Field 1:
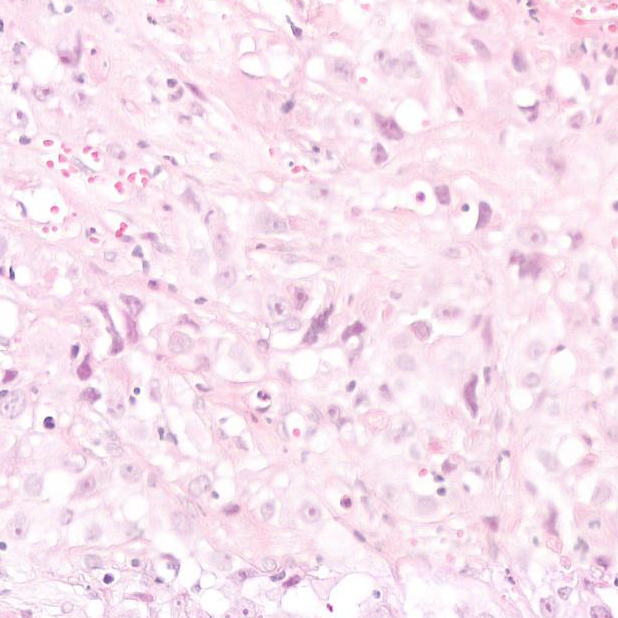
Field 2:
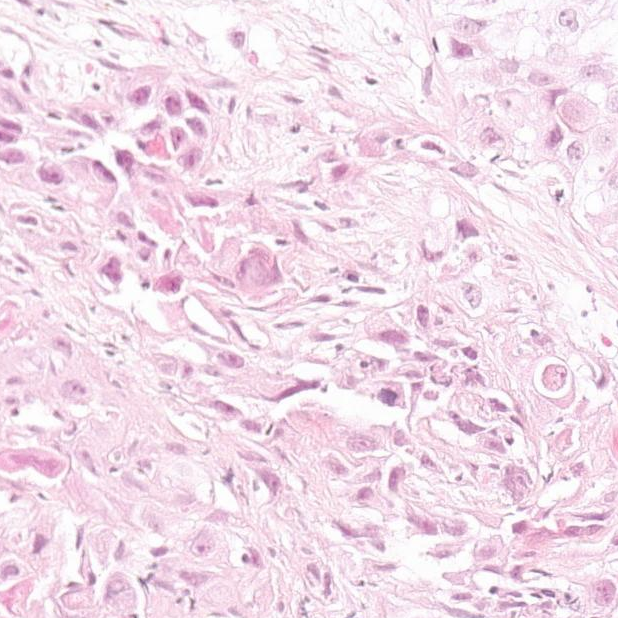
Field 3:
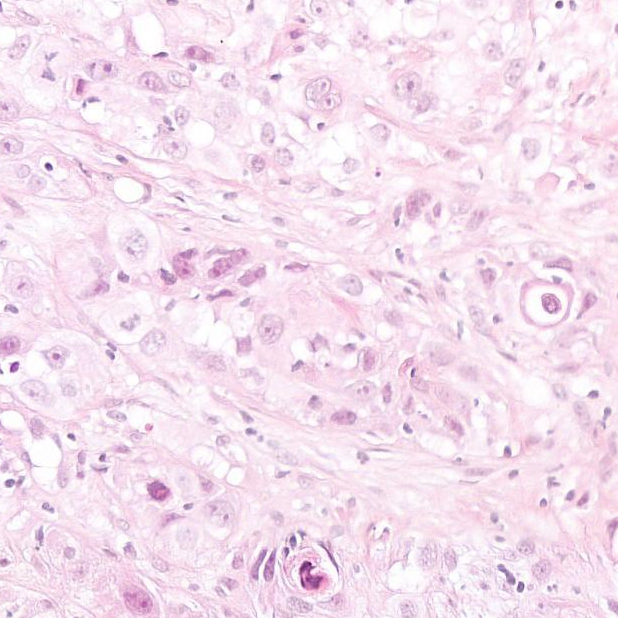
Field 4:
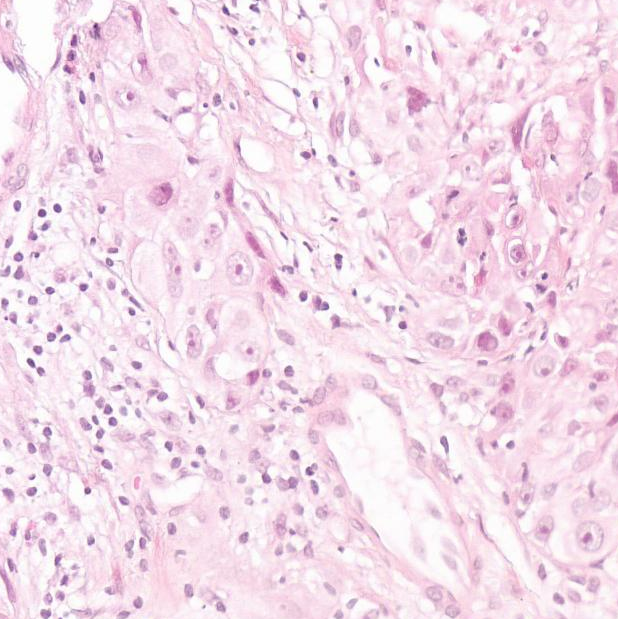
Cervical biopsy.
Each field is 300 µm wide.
Field 1: invasive cancer (squamous carcinoma).
Field 2: invasive cancer (squamous carcinoma).
Field 3: invasive cancer (squamous carcinoma).
Field 4: invasive cancer (squamous carcinoma).